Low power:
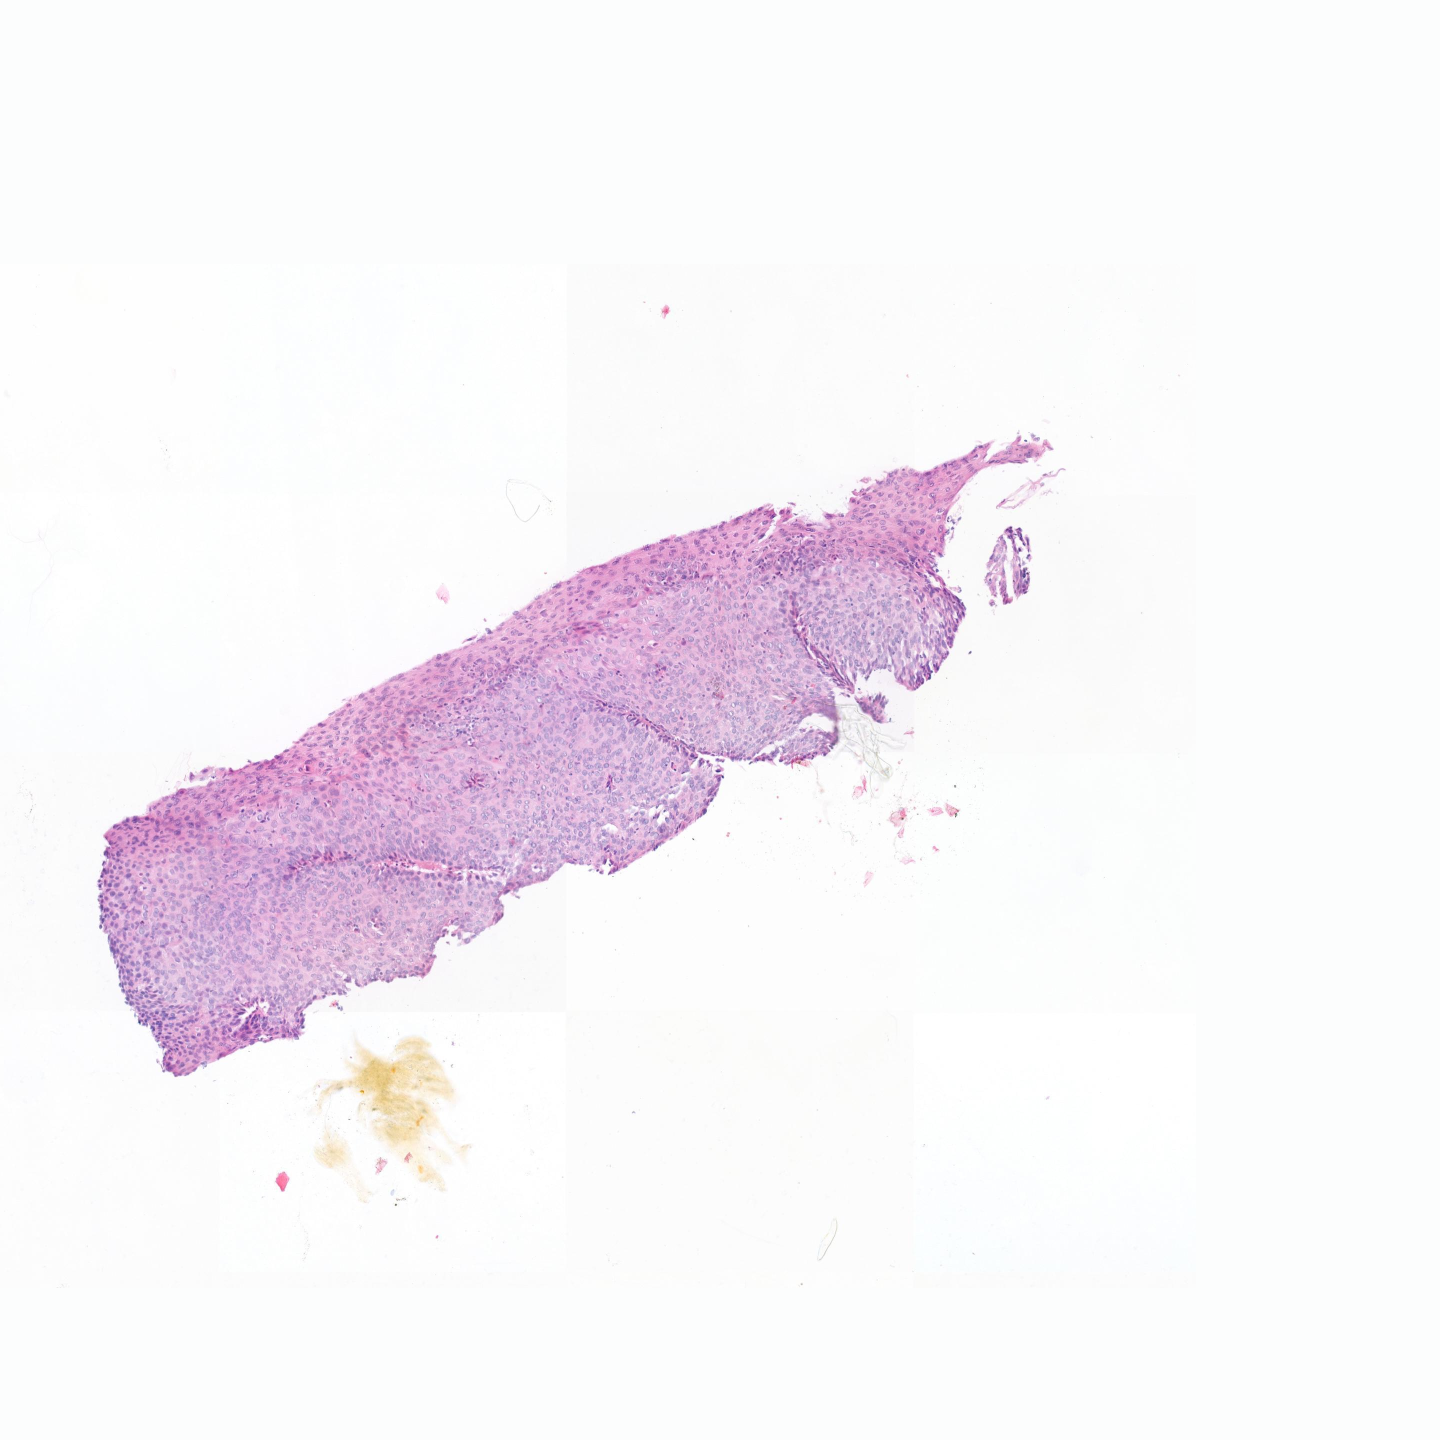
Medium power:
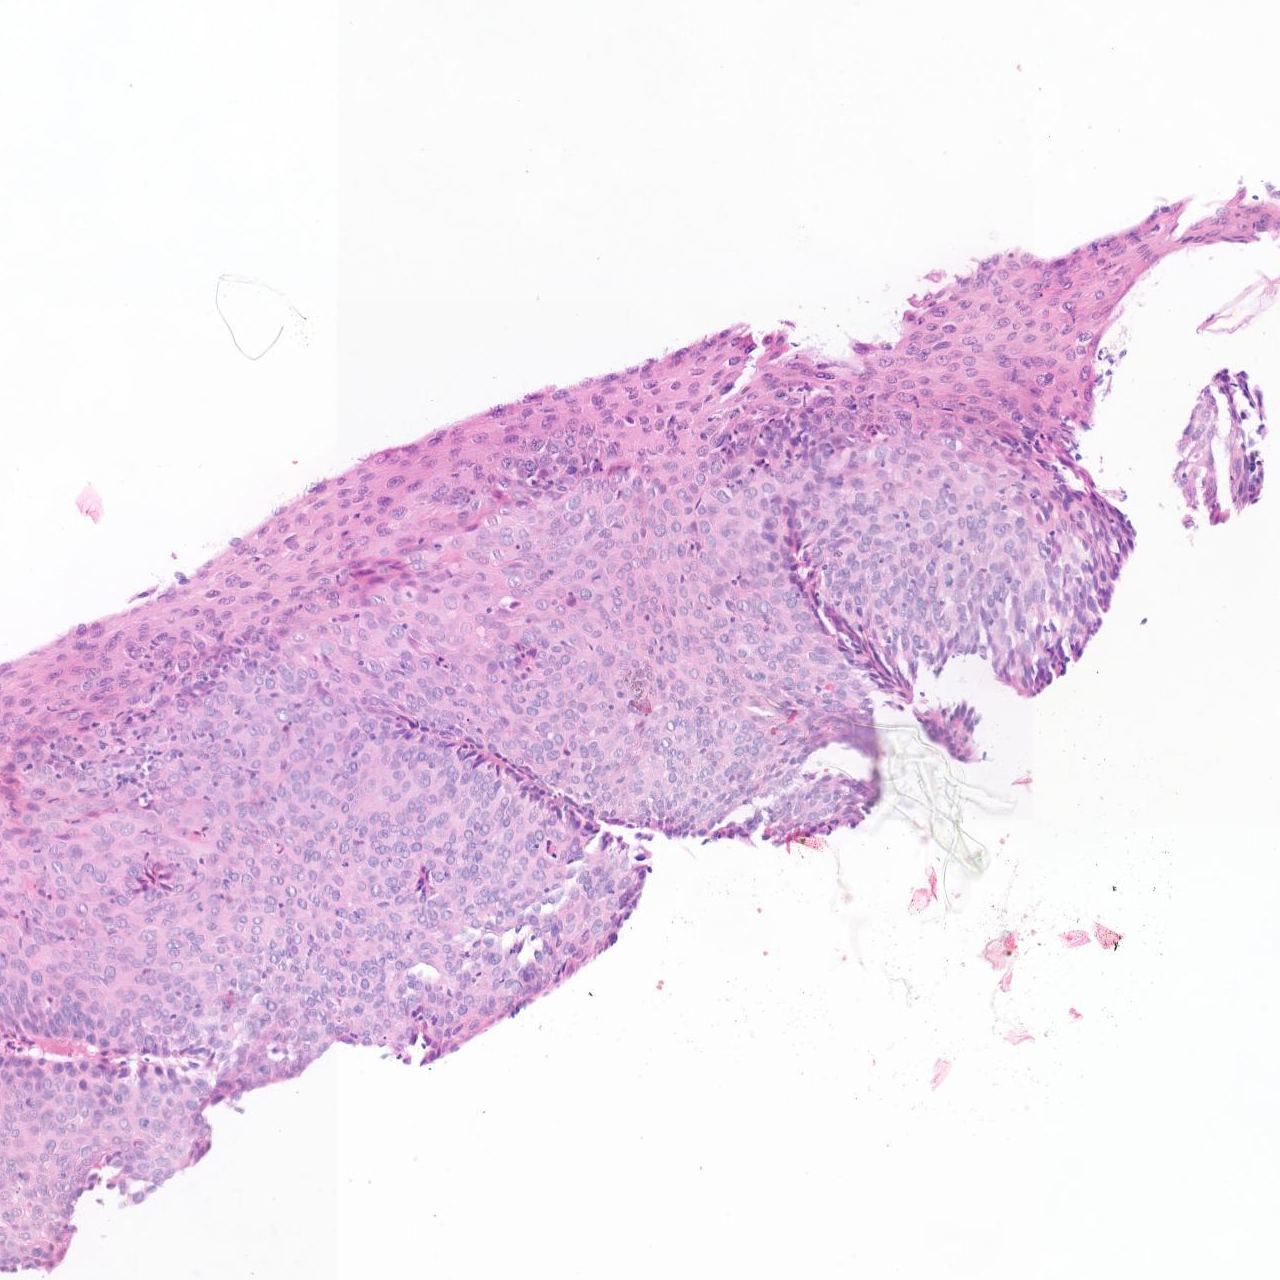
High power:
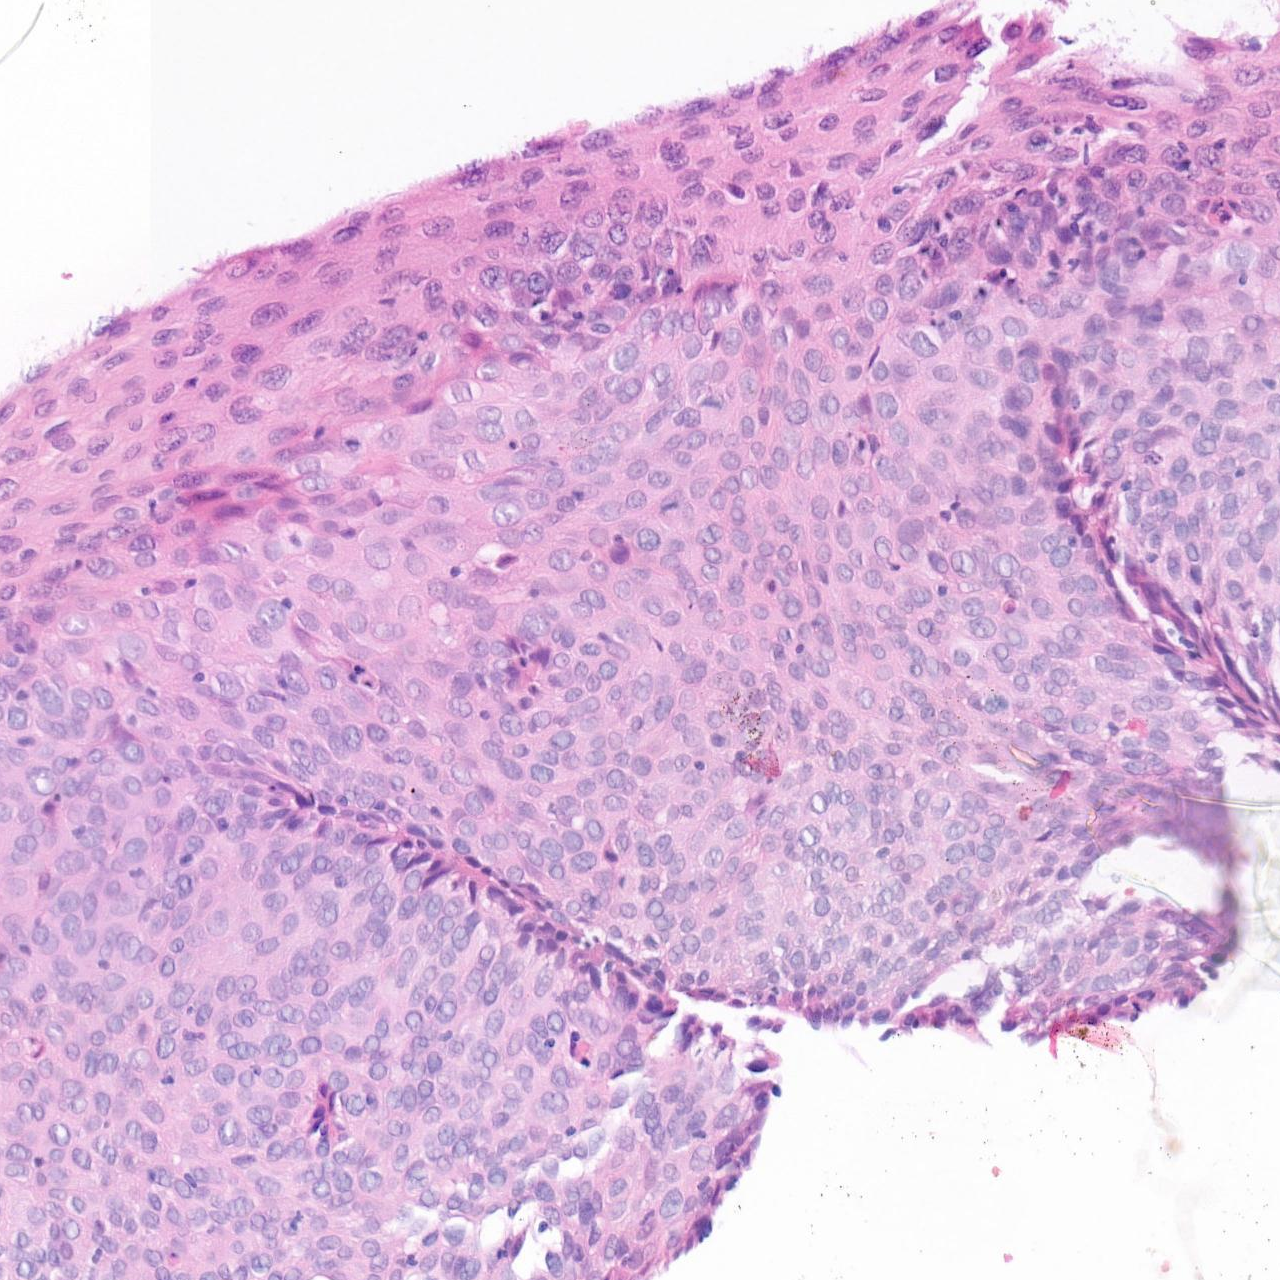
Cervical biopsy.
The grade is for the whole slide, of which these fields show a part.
Slide grade: HSIL (high-grade squamous intraepithelial lesion).